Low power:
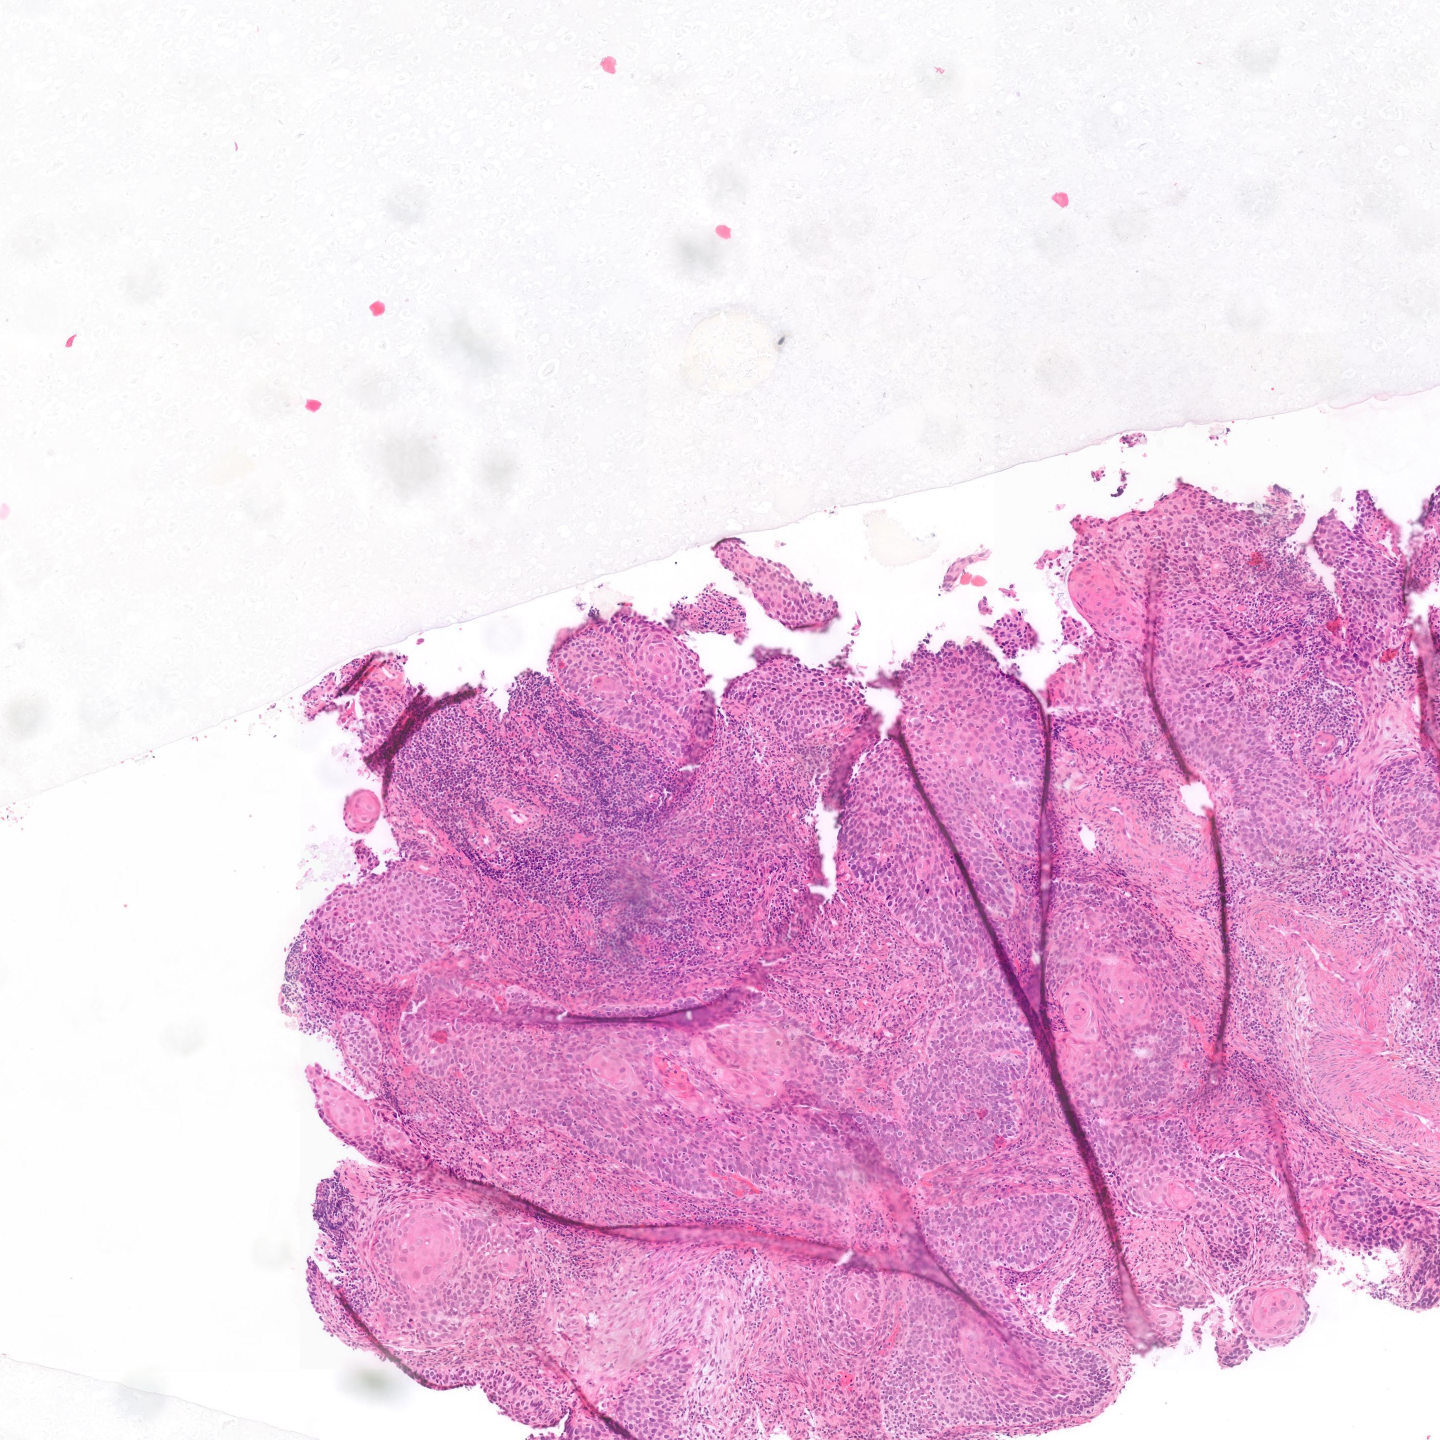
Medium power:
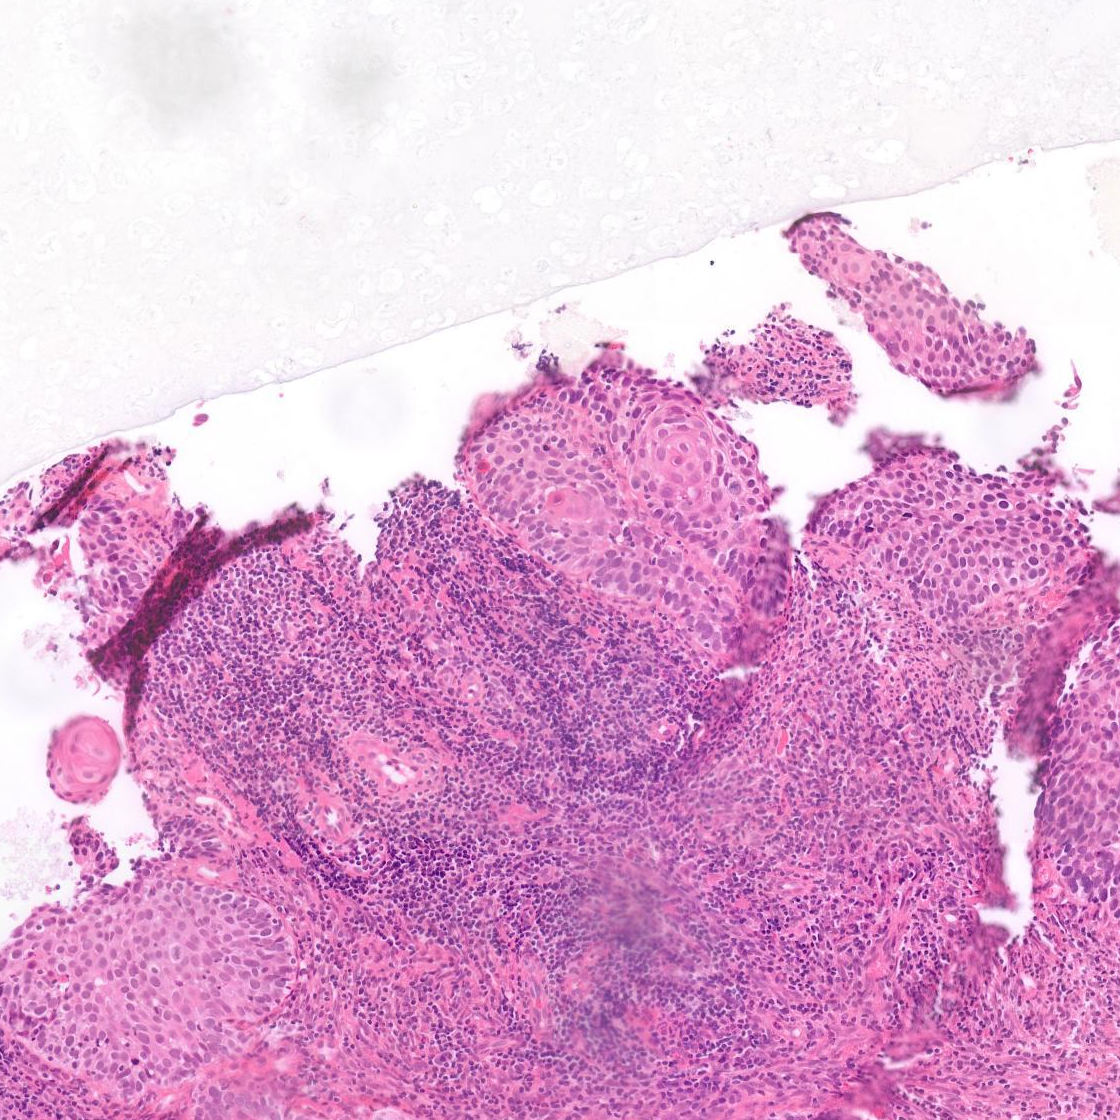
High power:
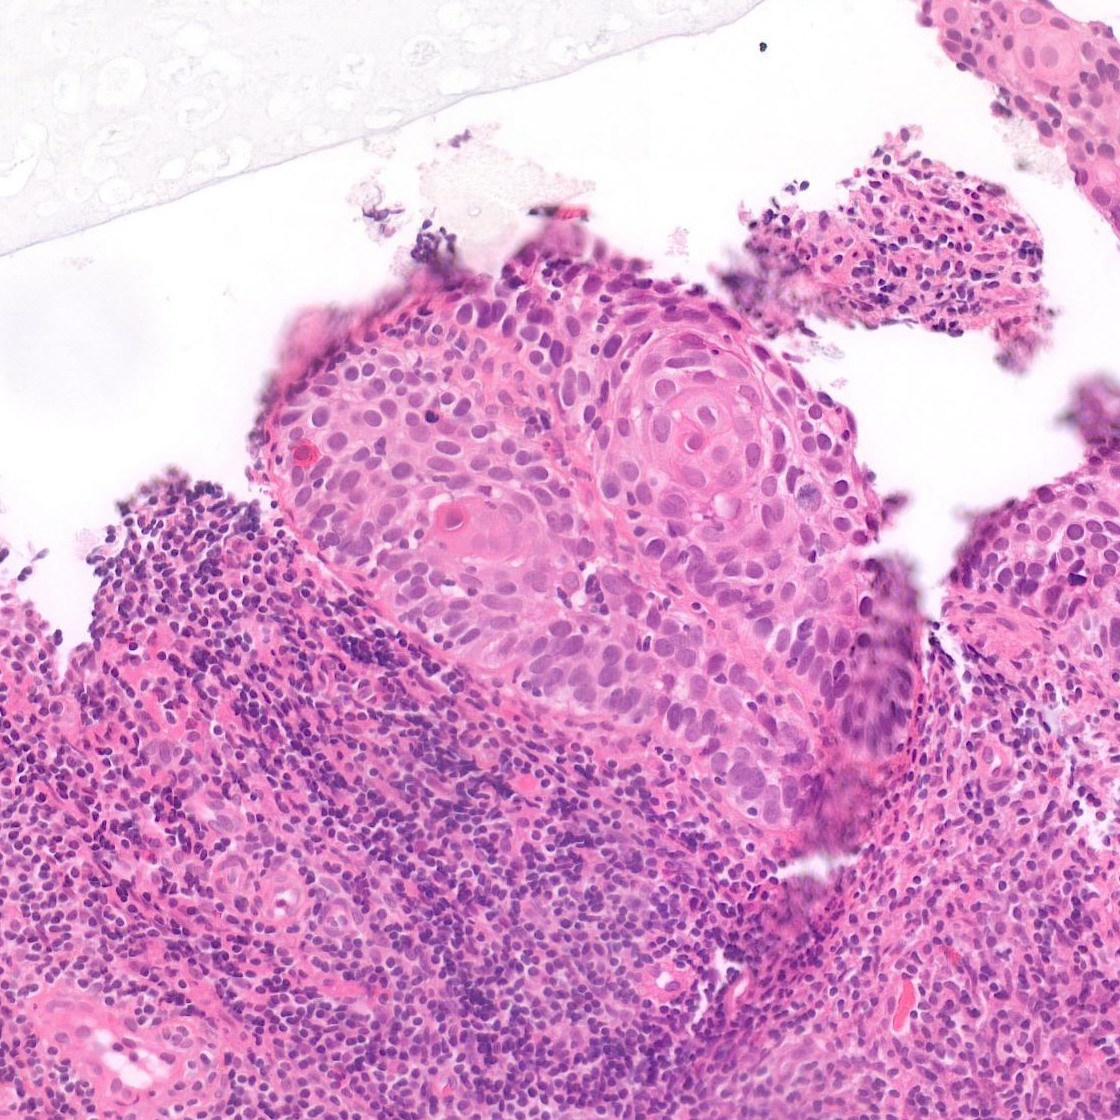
Cervical biopsy.
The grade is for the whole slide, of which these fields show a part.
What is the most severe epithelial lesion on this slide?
Invasive squamous carcinoma.